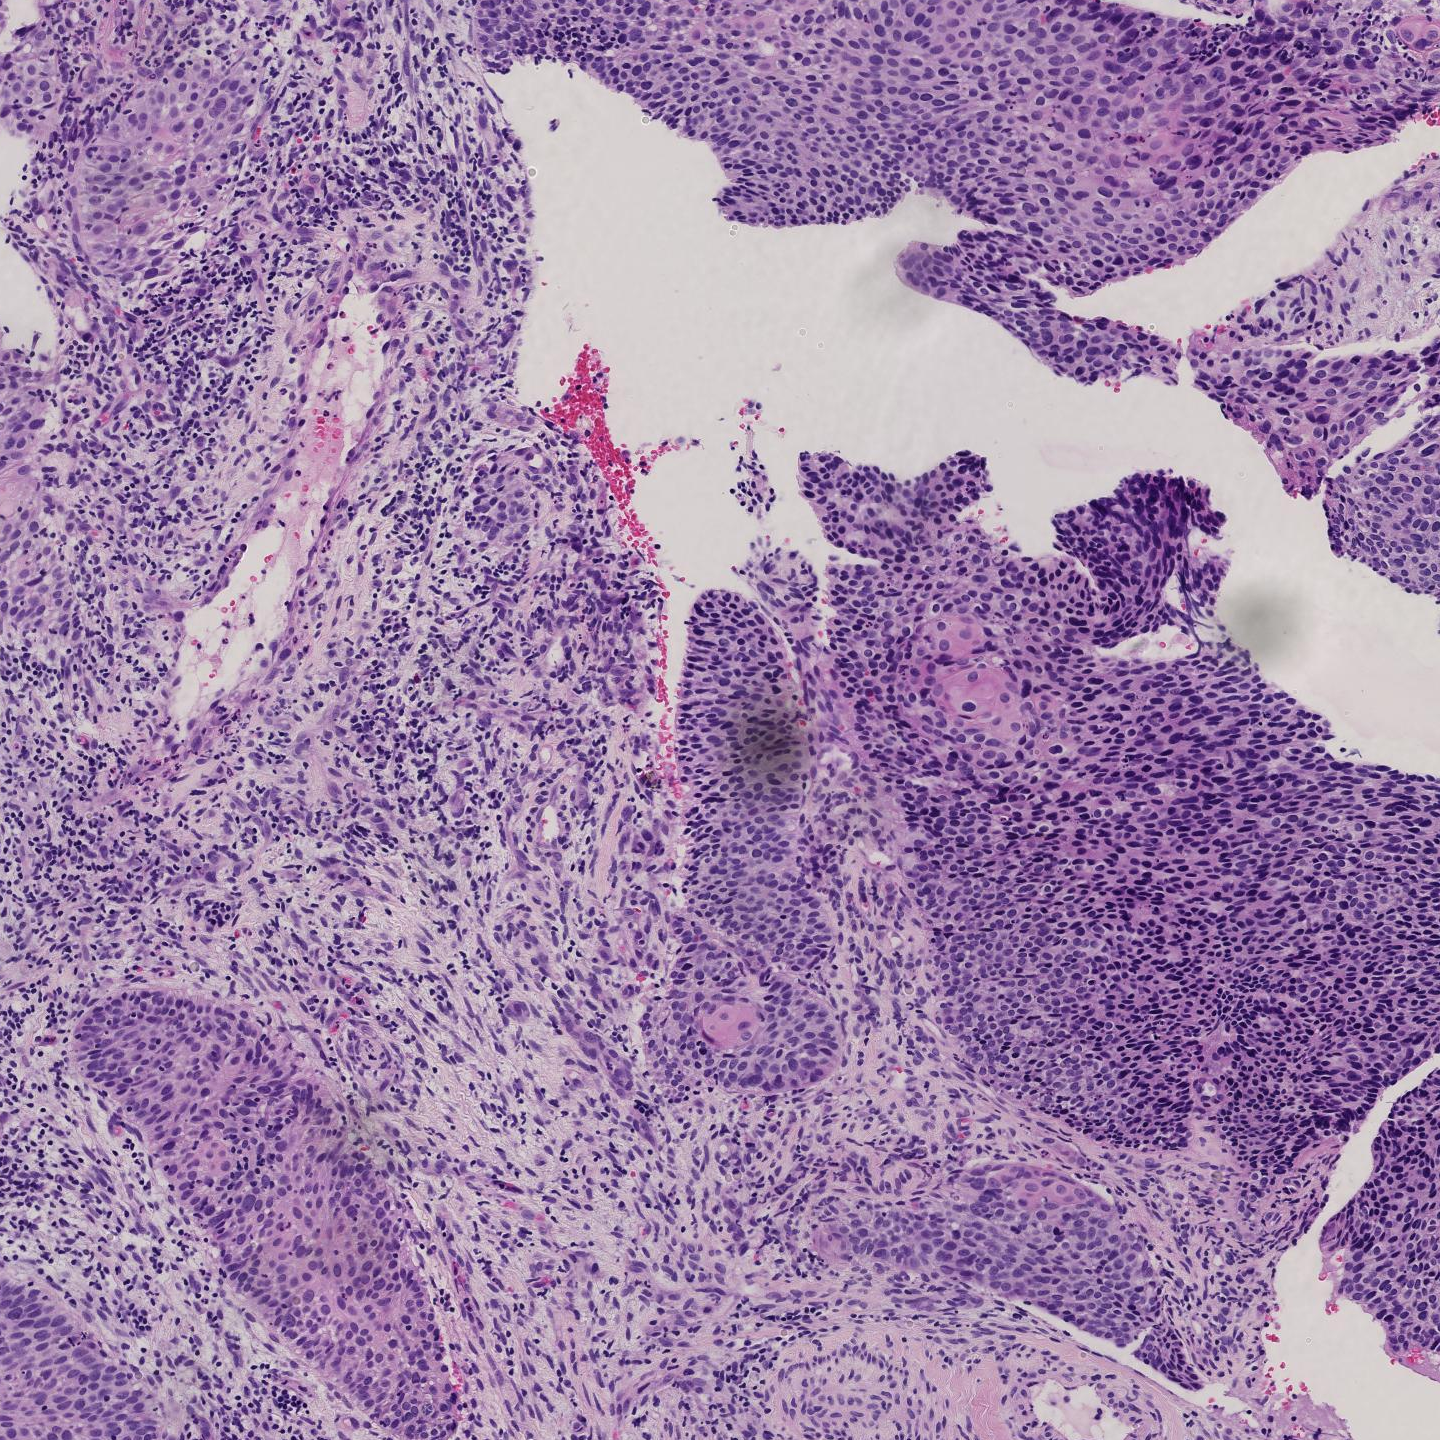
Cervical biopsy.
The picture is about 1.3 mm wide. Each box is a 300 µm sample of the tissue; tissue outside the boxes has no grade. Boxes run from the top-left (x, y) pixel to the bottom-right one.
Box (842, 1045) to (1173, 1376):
Invasive squamous carcinoma.
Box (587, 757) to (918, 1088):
Invasive squamous carcinoma.